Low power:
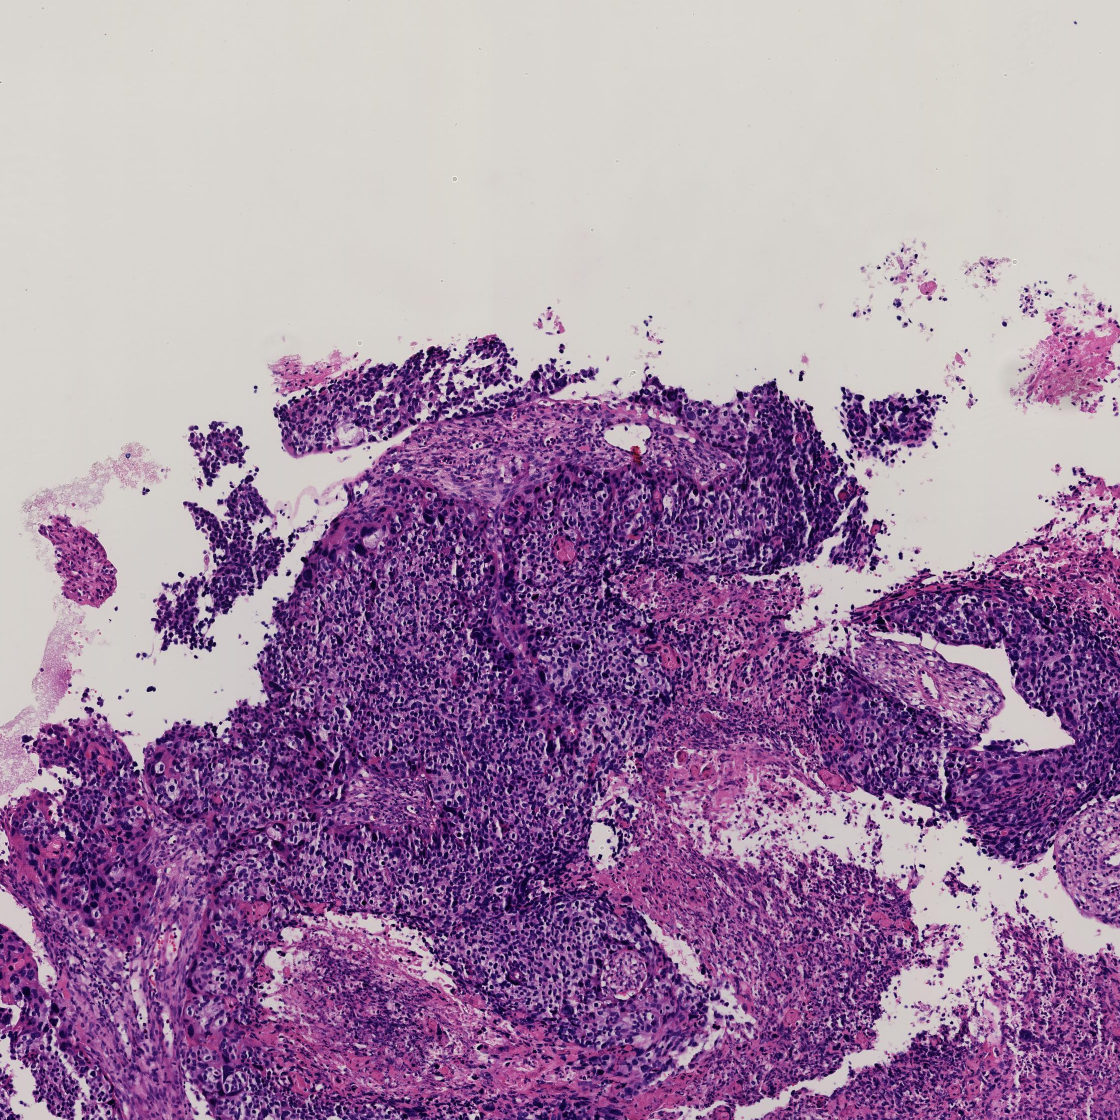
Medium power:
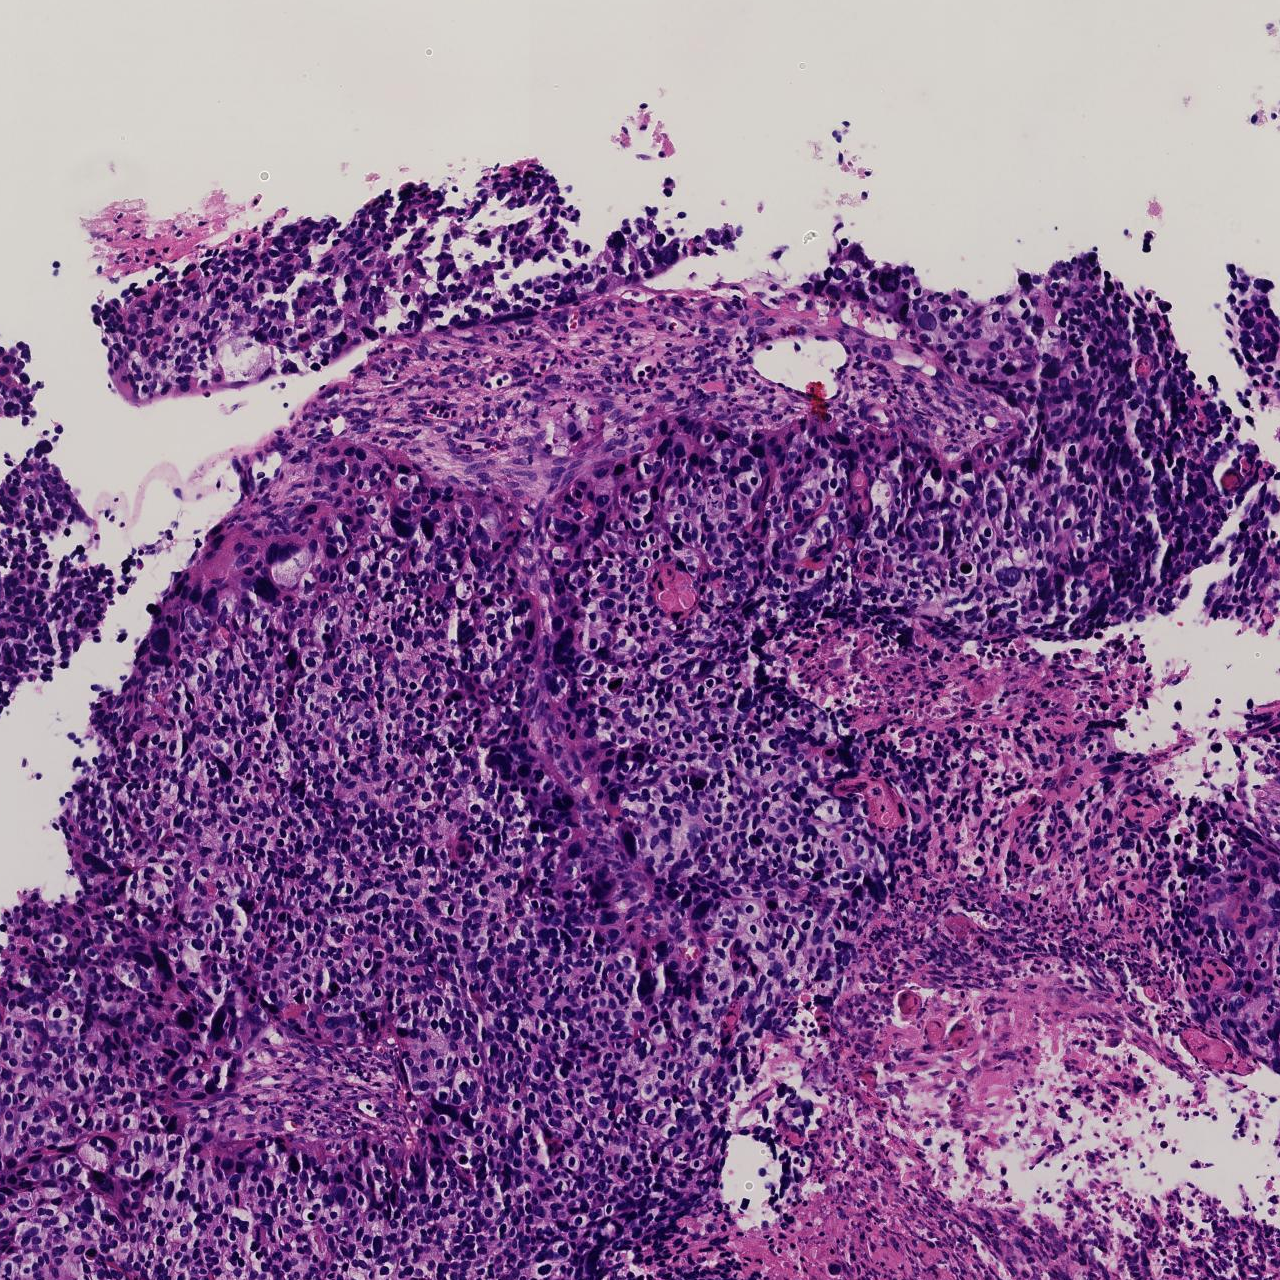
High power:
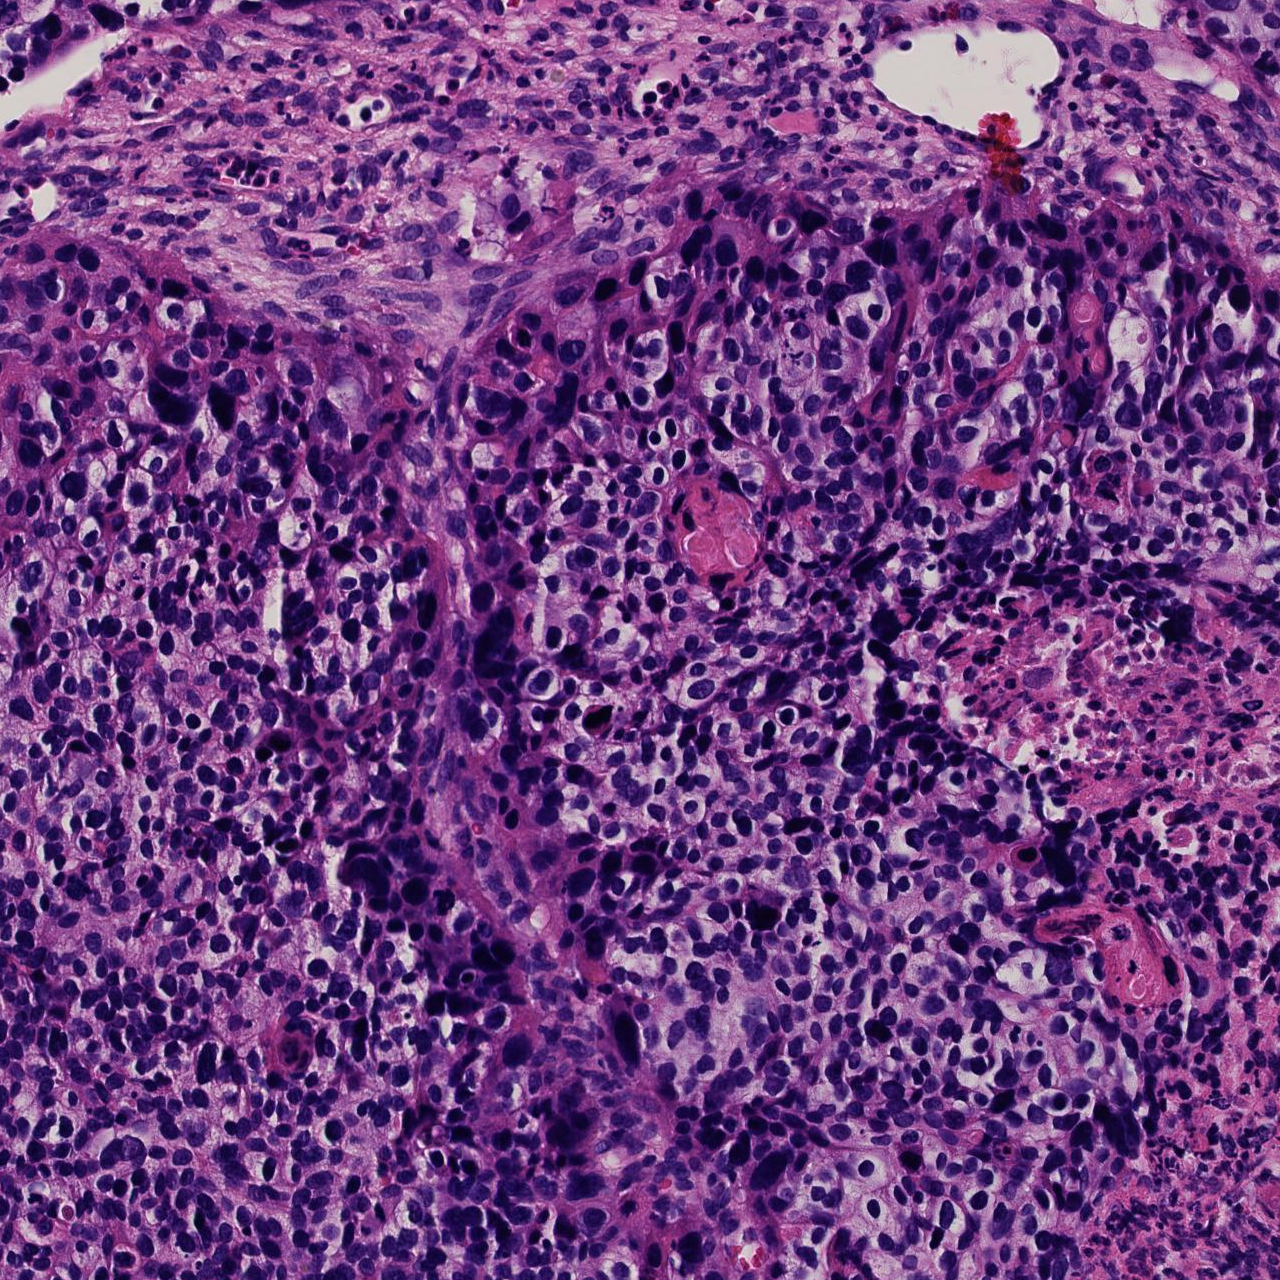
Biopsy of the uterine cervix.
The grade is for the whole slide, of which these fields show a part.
Most severe finding on the slide: invasive squamous carcinoma.